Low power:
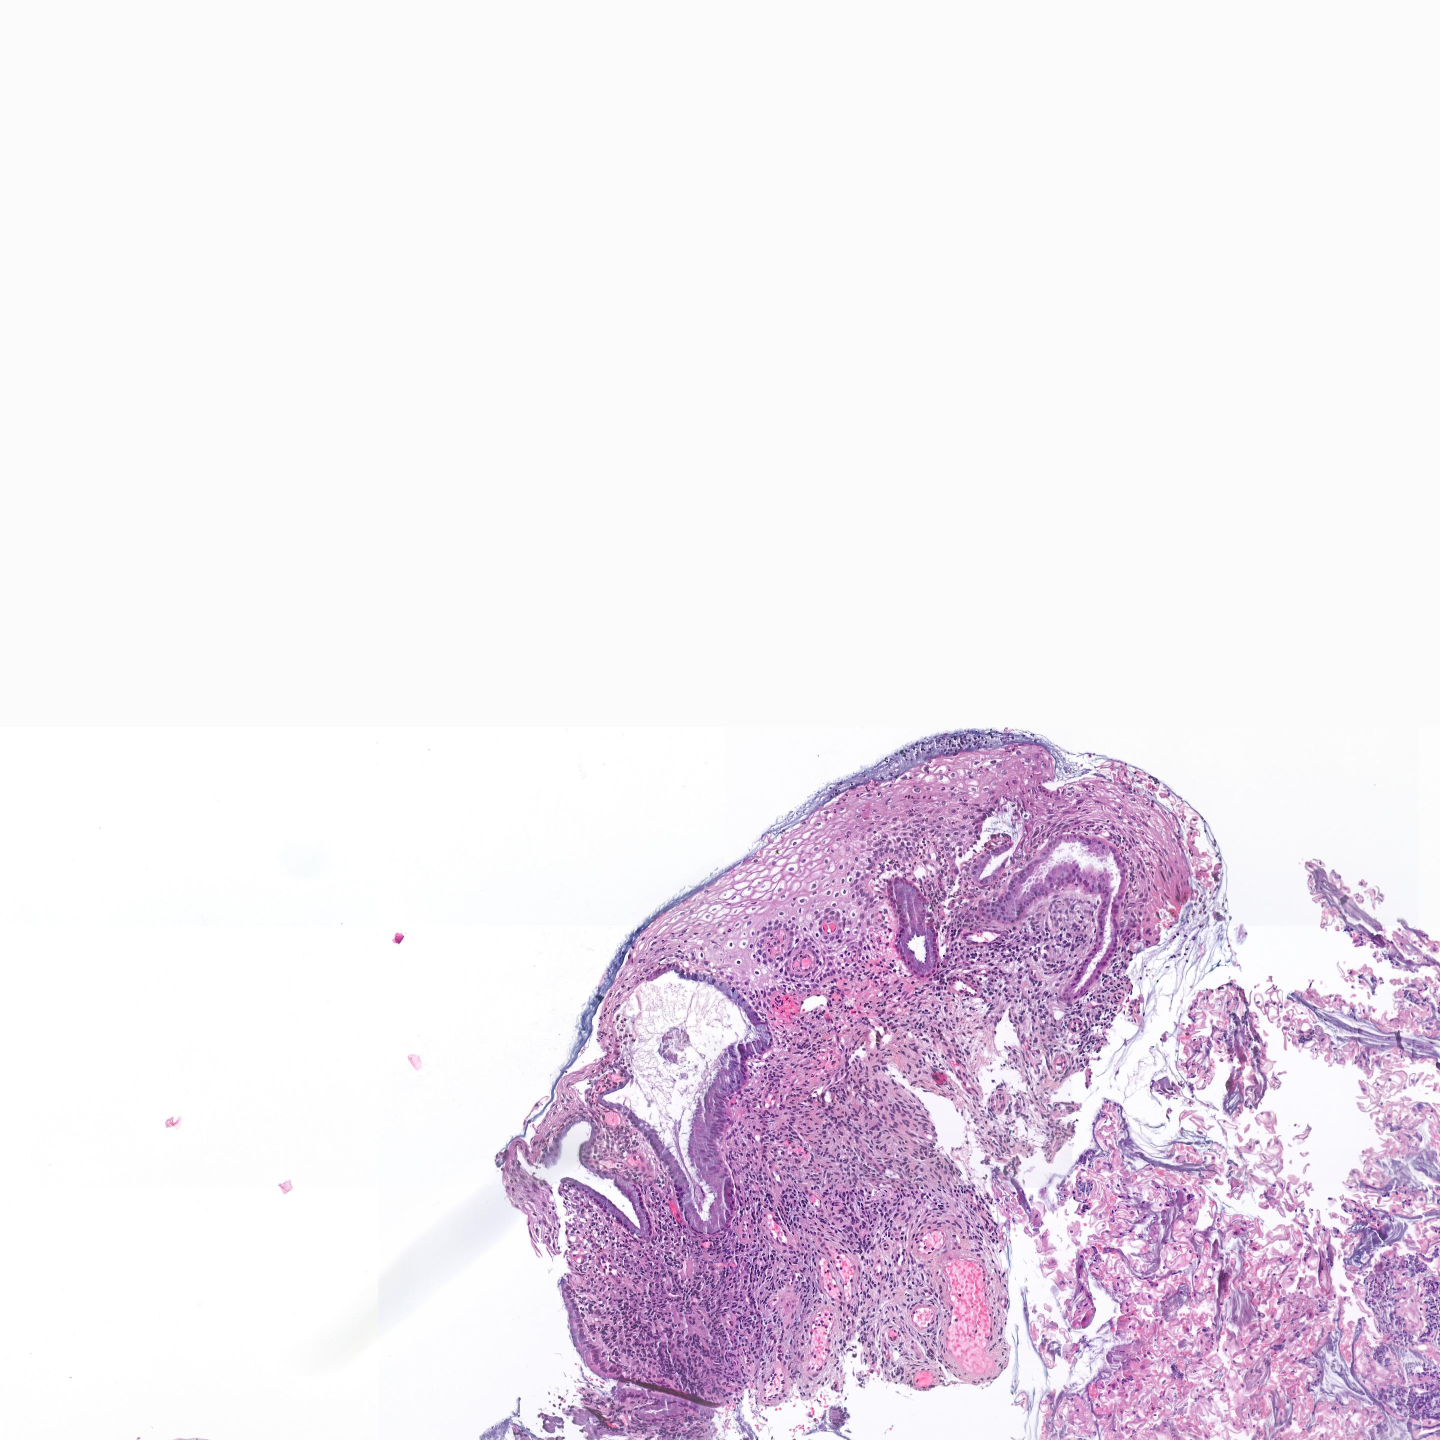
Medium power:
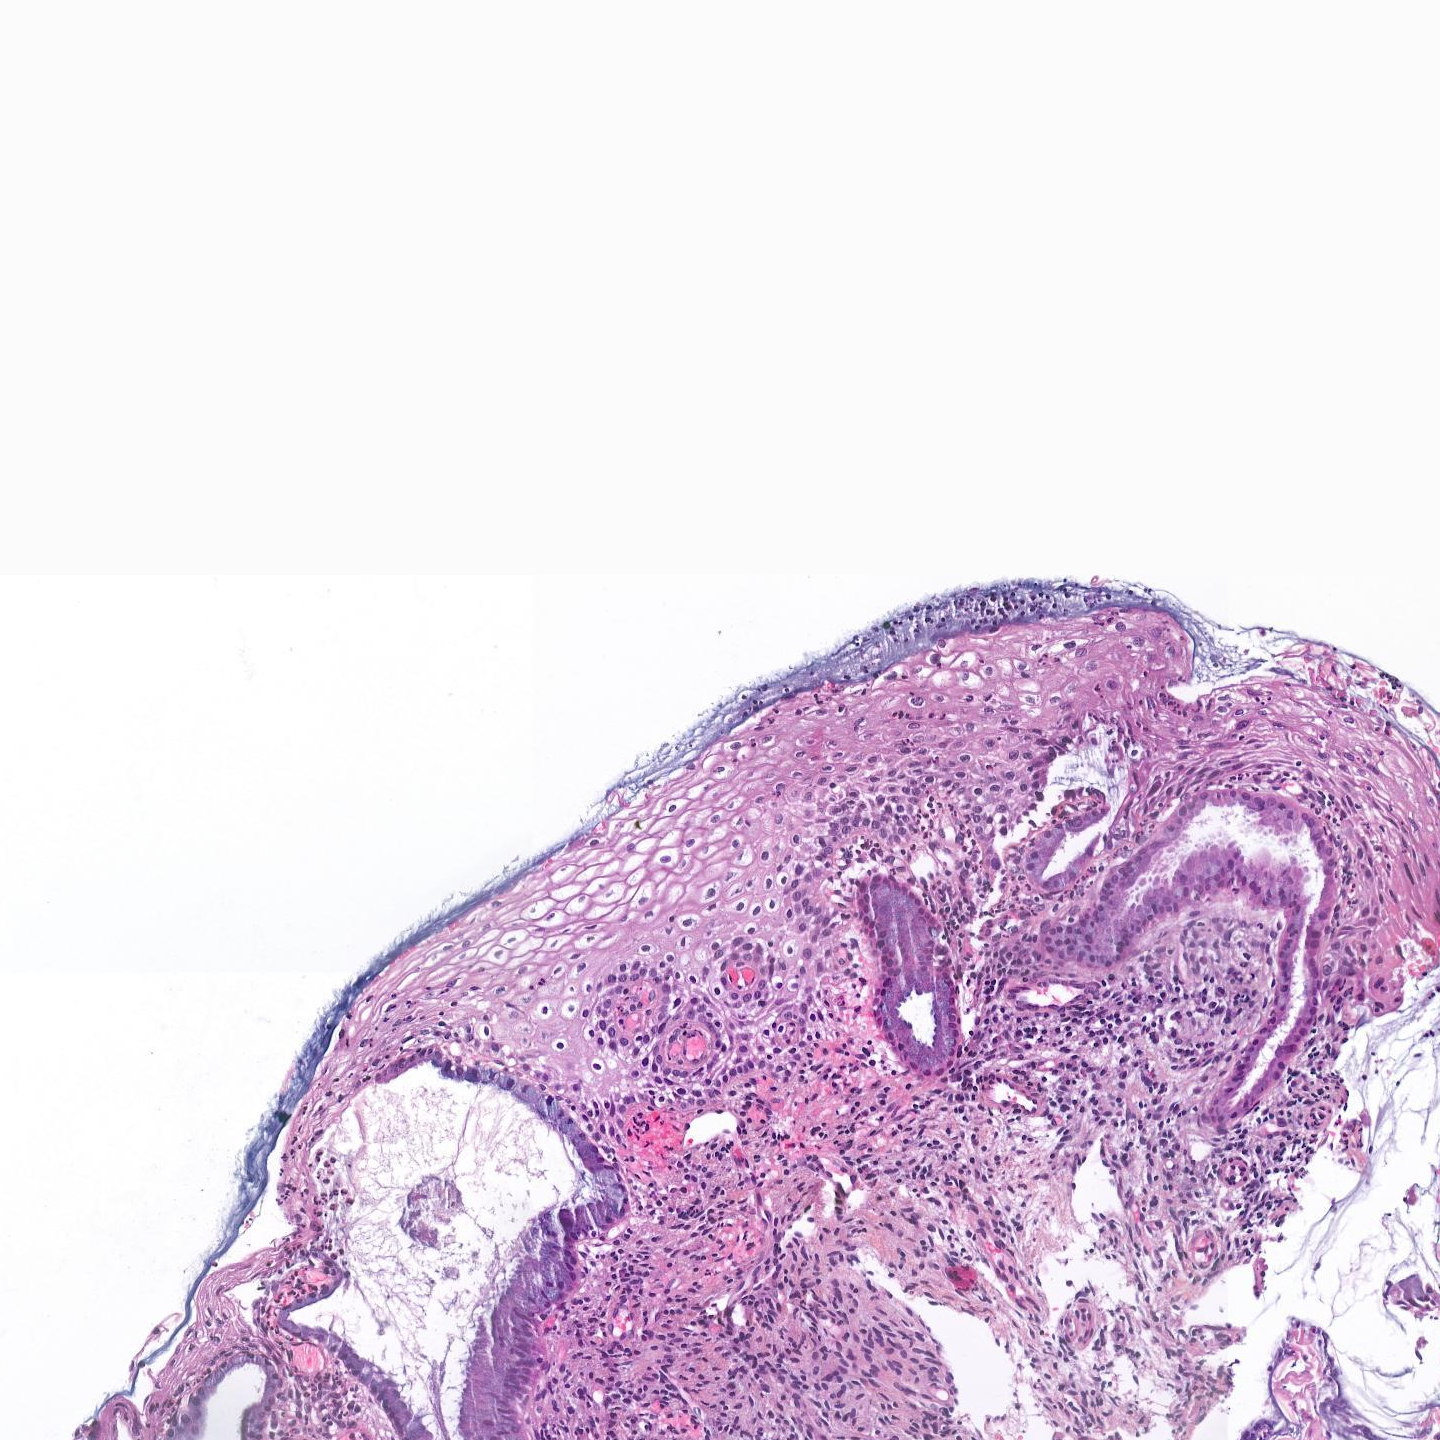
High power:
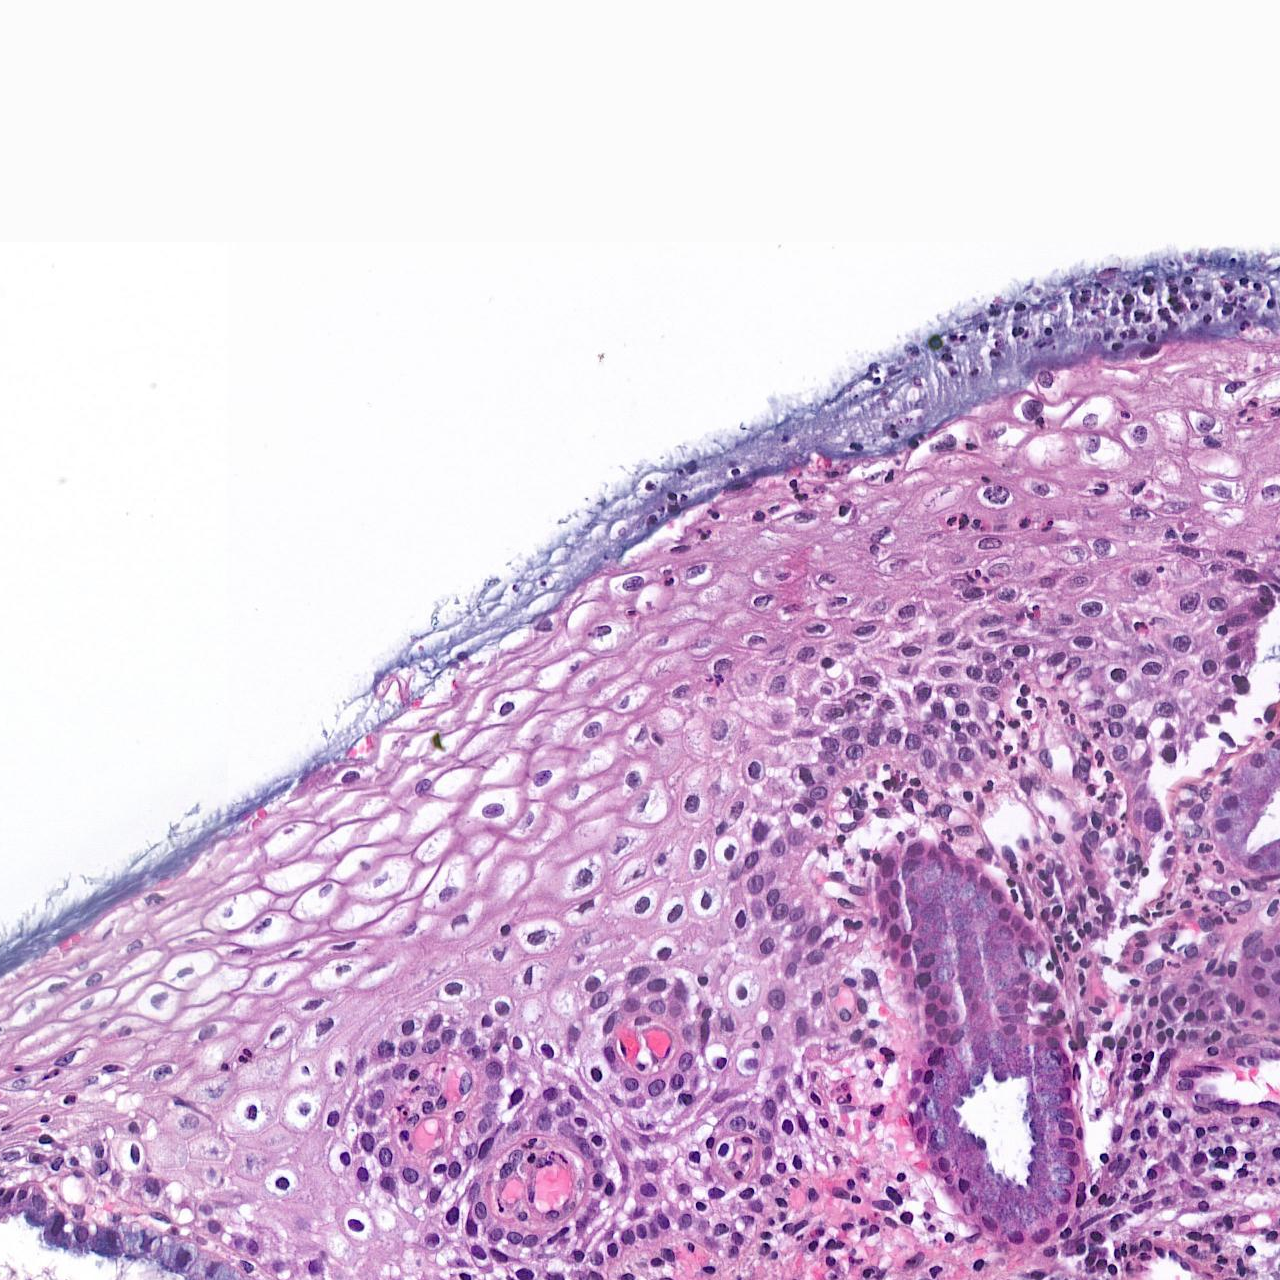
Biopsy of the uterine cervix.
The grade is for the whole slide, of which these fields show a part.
LSIL (low-grade squamous intraepithelial lesion).